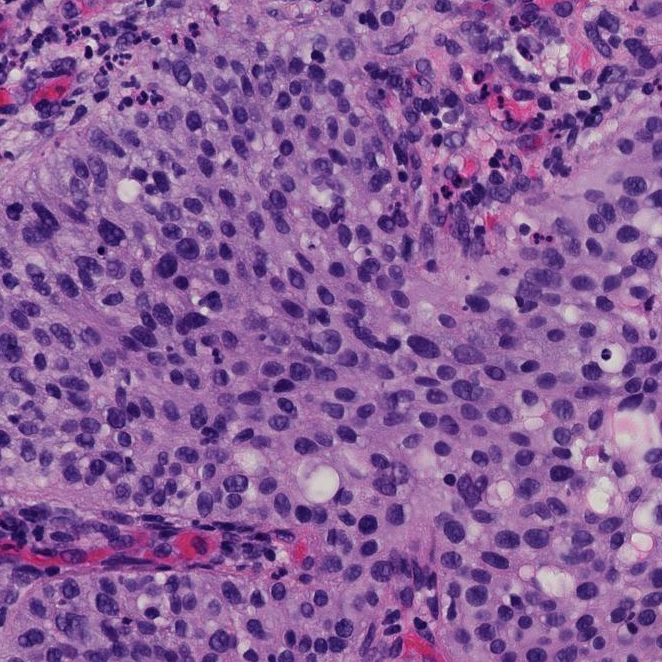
Biopsy of the uterine cervix.
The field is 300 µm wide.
Invasive cancer (squamous carcinoma).